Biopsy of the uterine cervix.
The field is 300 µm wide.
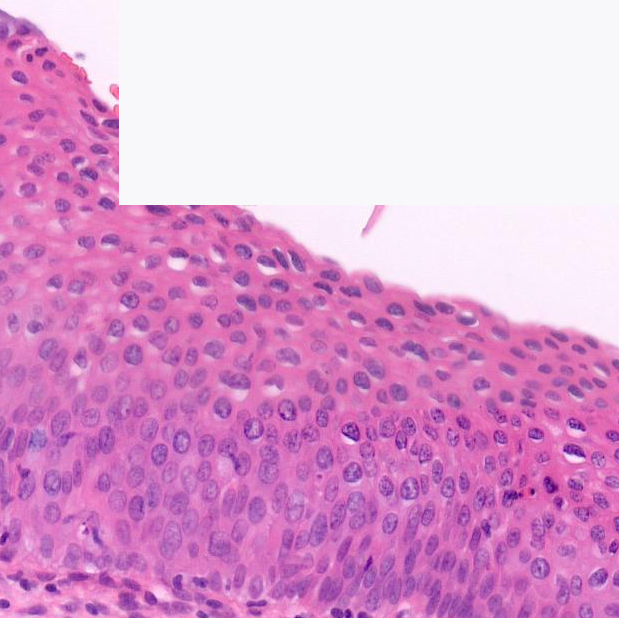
HSIL (high-grade squamous intraepithelial lesion).